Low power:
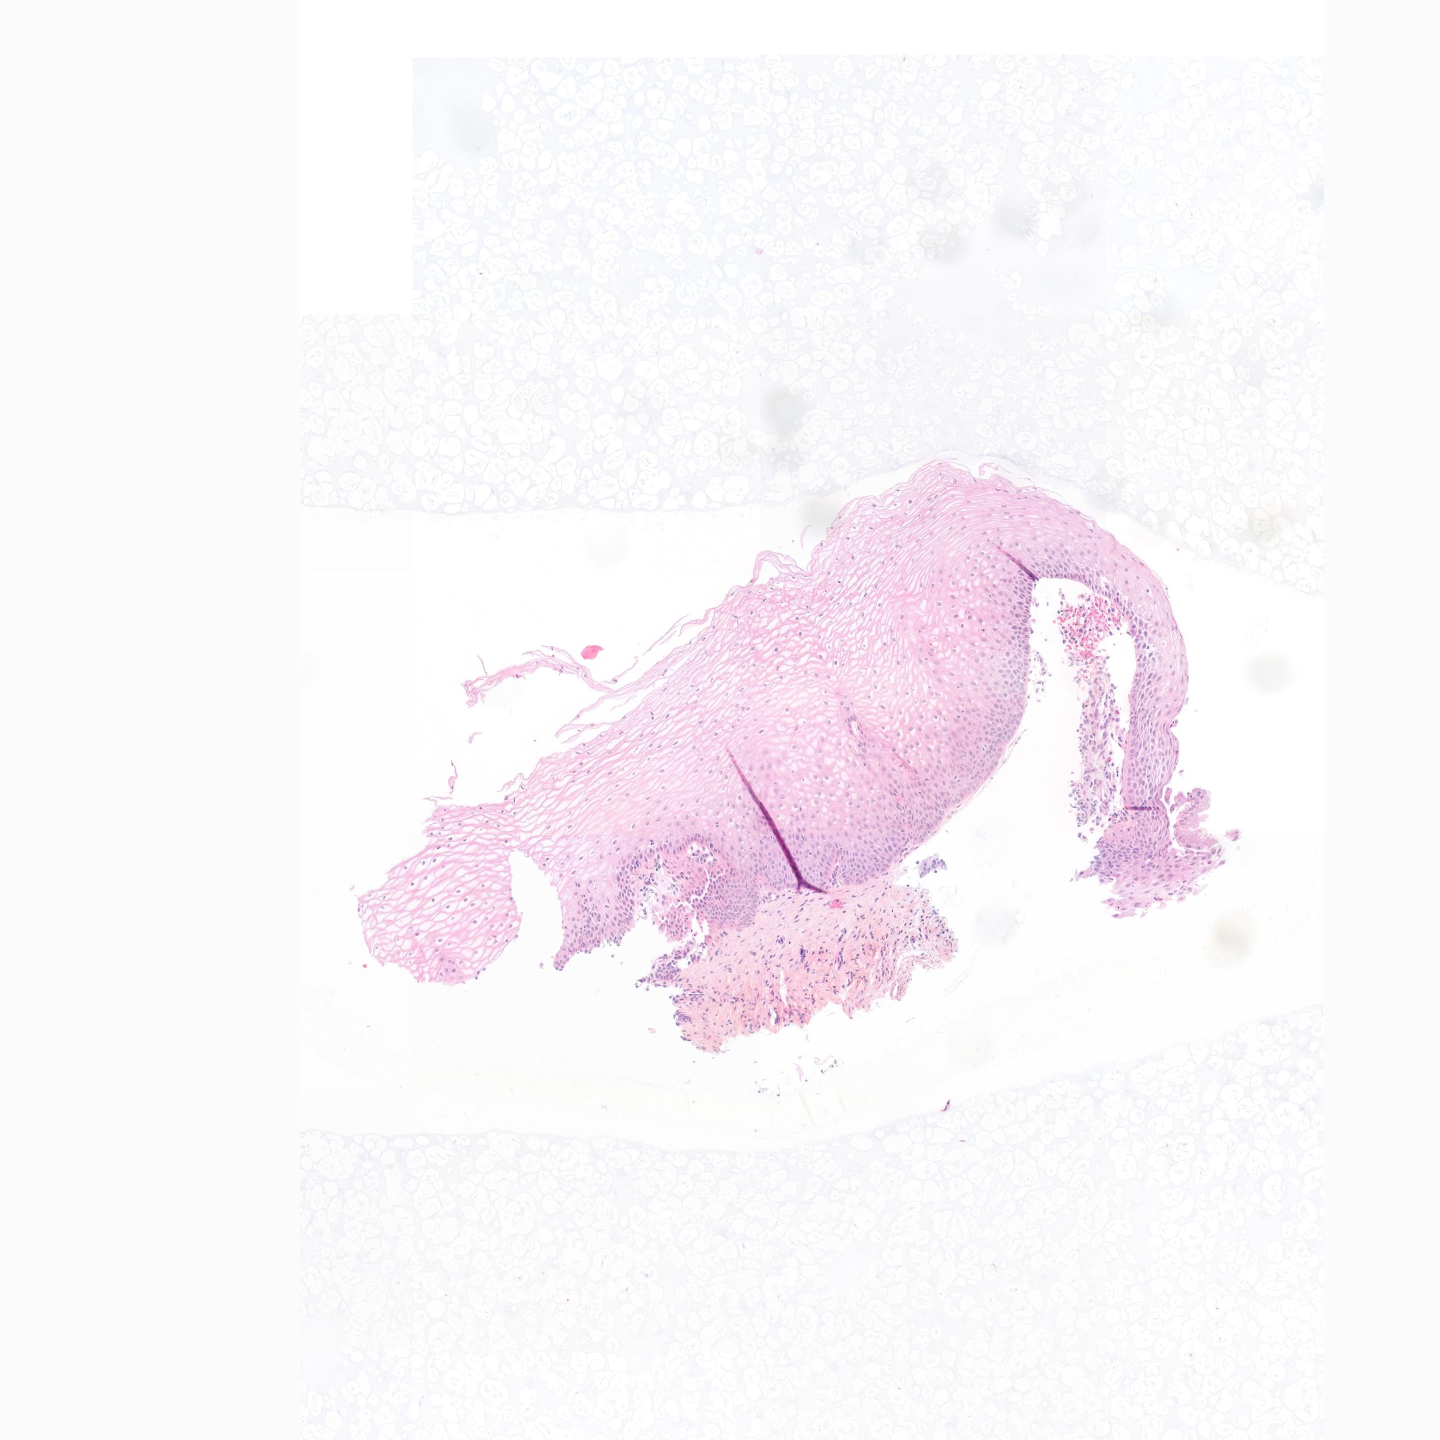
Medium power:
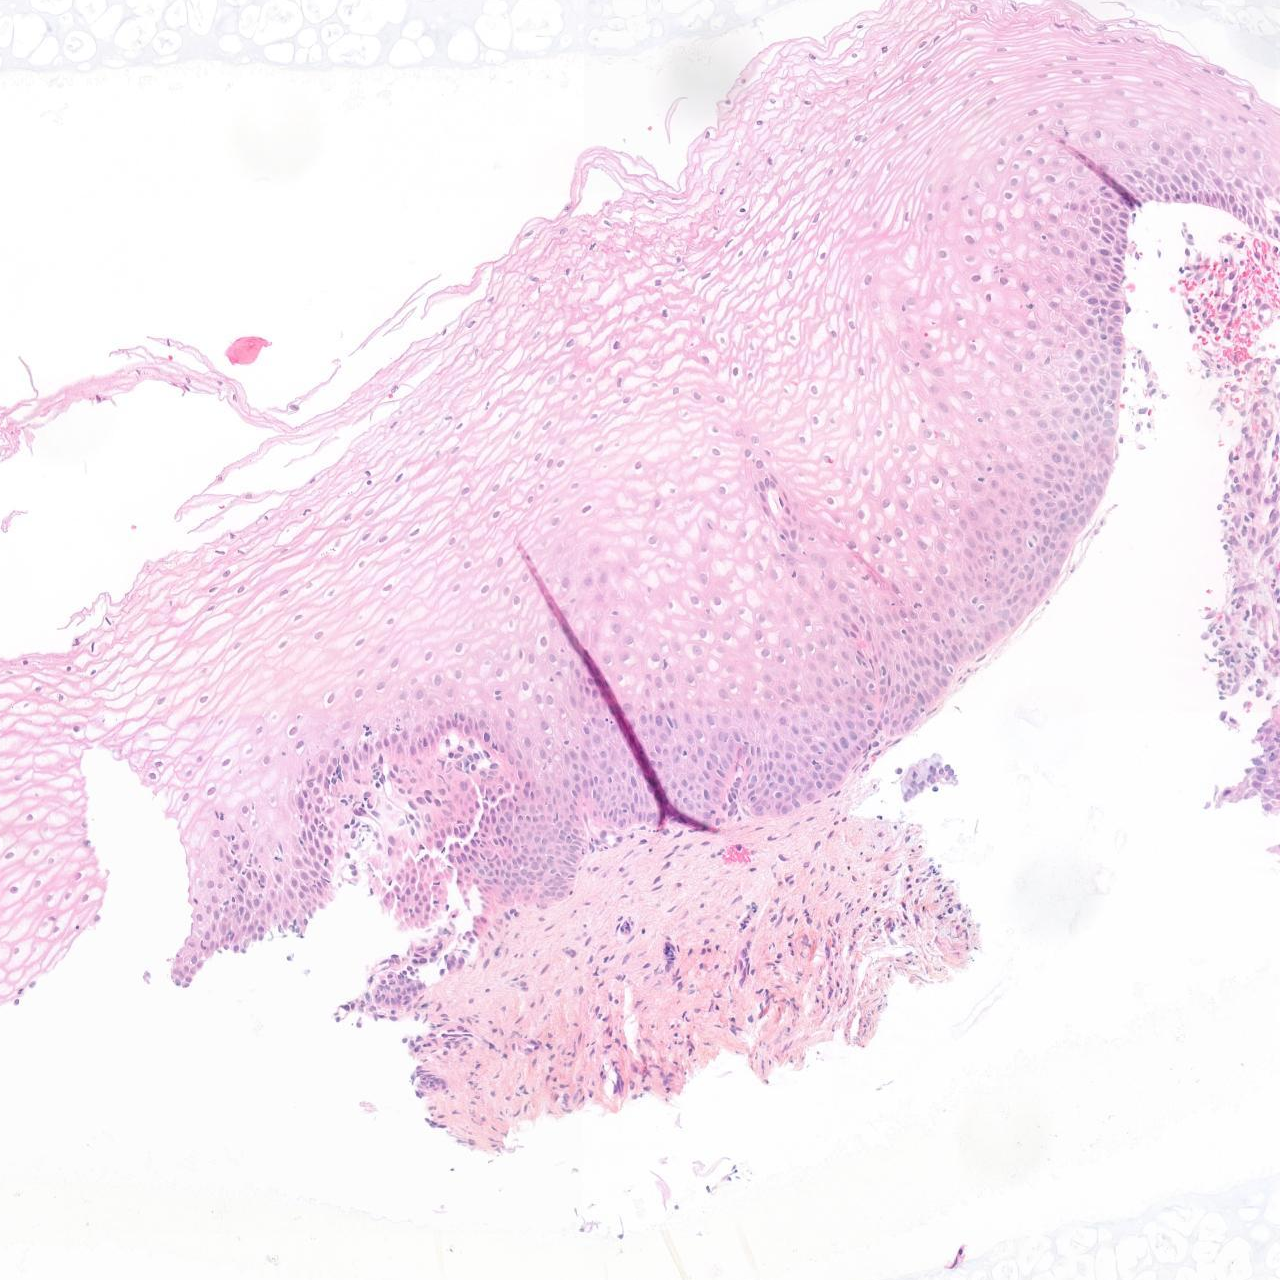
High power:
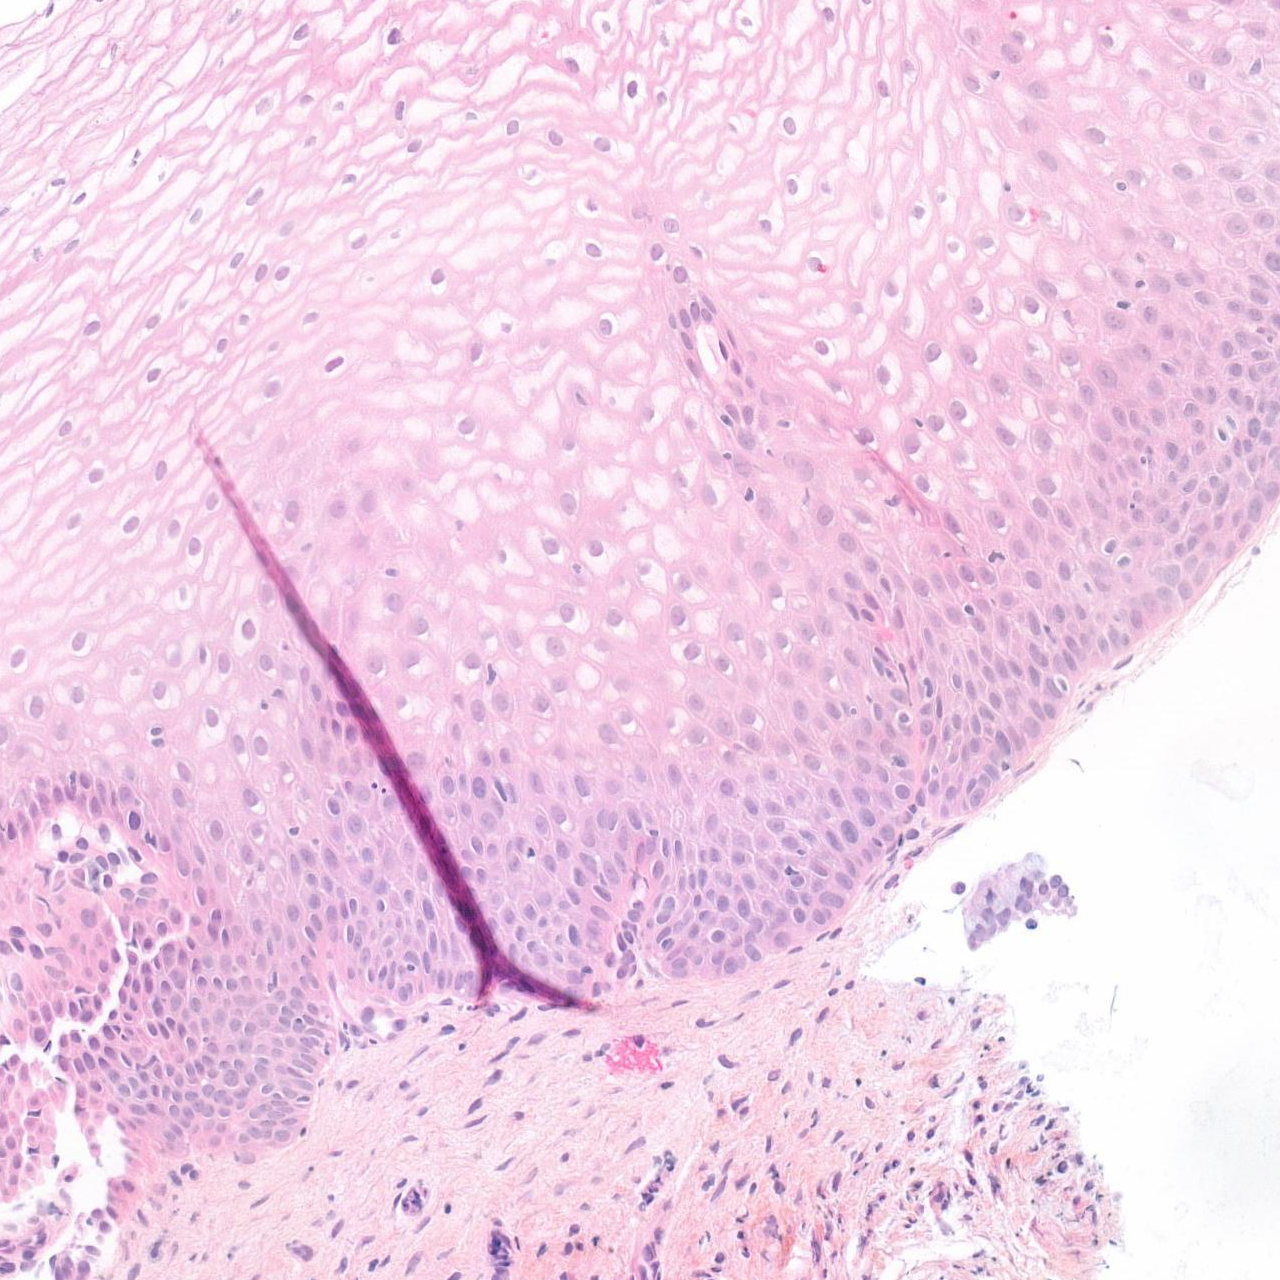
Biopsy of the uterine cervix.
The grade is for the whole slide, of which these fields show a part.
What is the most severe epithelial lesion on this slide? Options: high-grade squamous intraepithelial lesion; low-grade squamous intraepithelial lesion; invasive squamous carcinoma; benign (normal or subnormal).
Low-grade squamous intraepithelial lesion.